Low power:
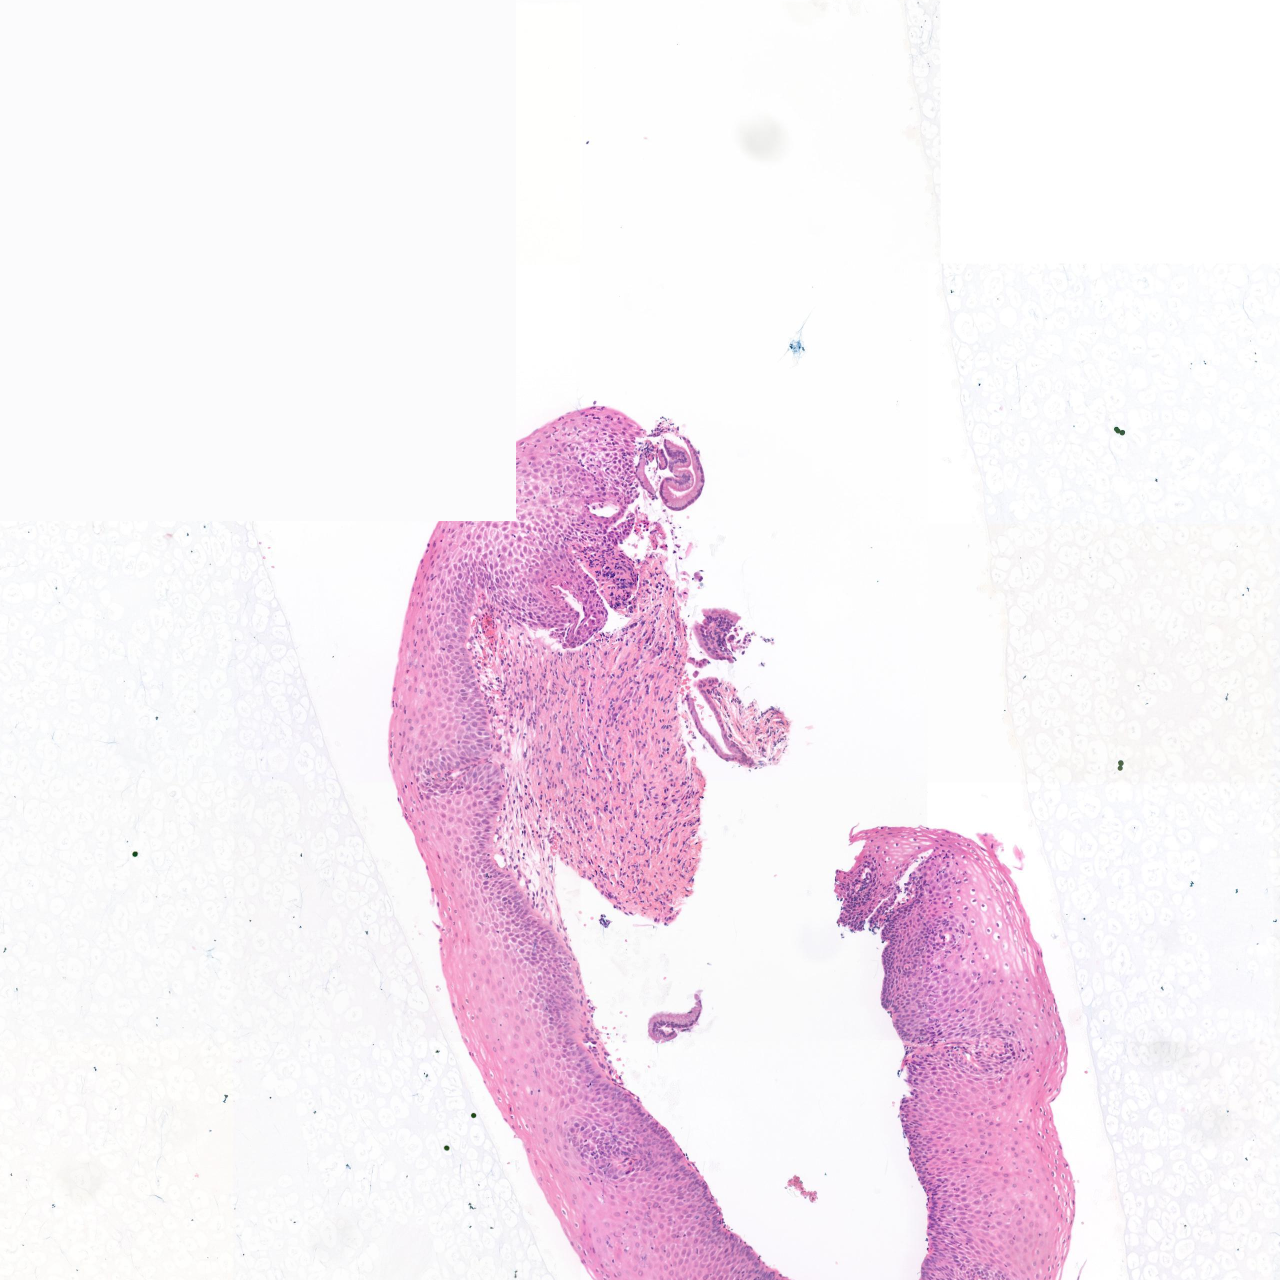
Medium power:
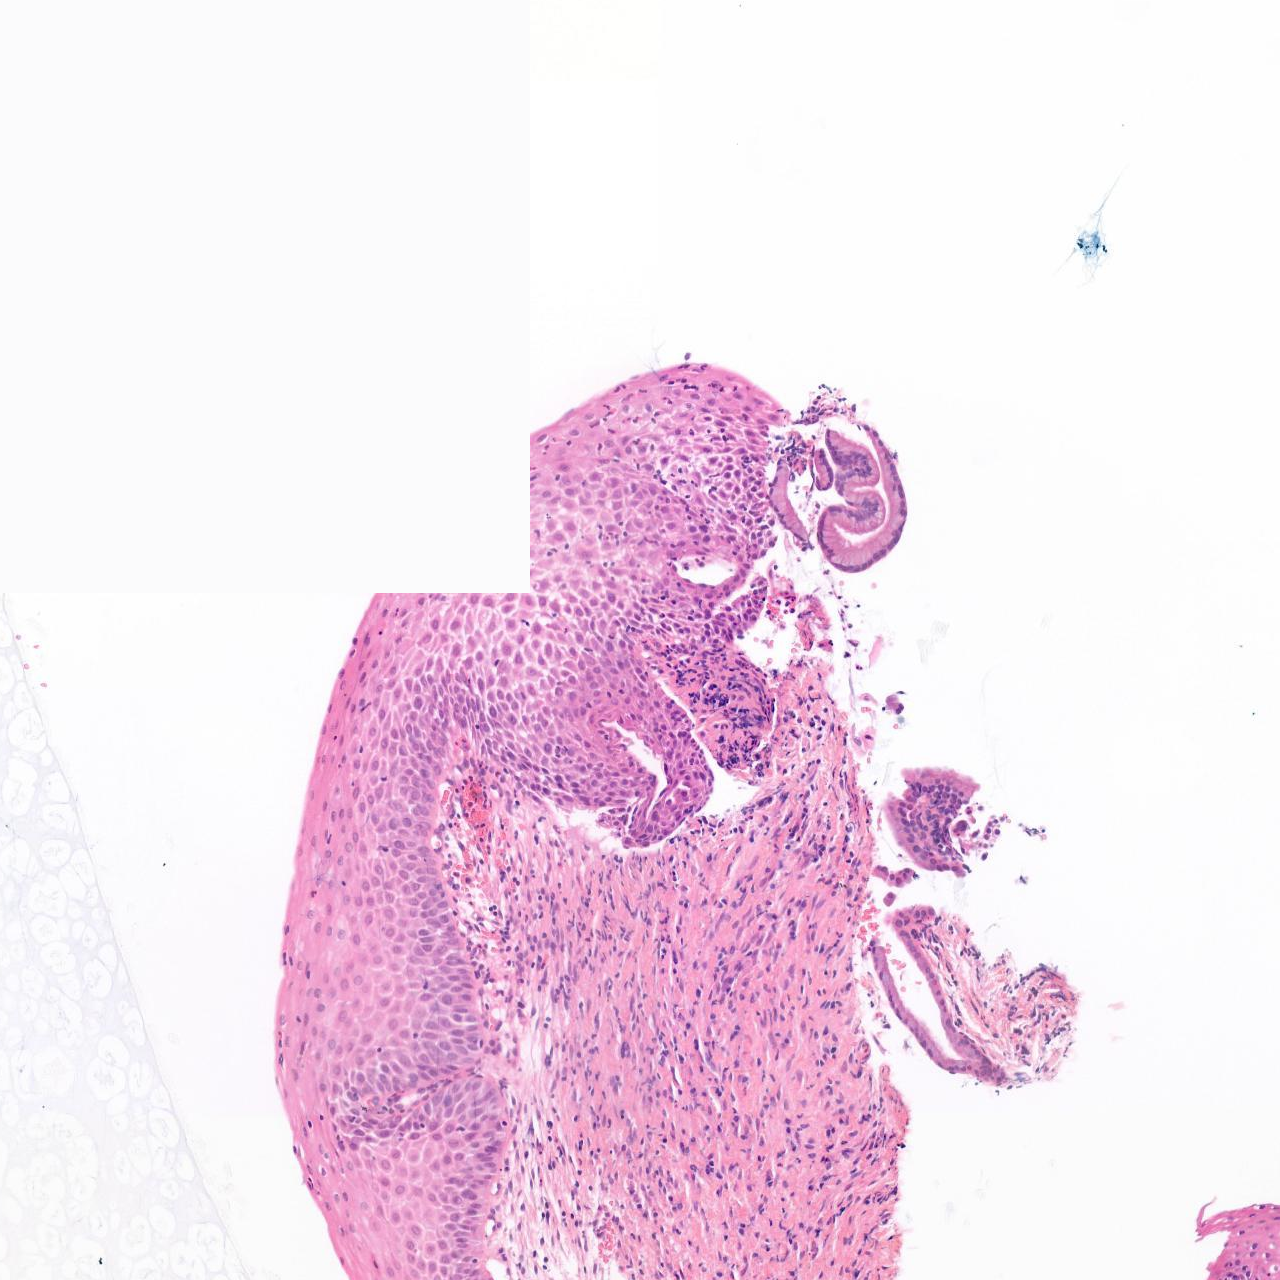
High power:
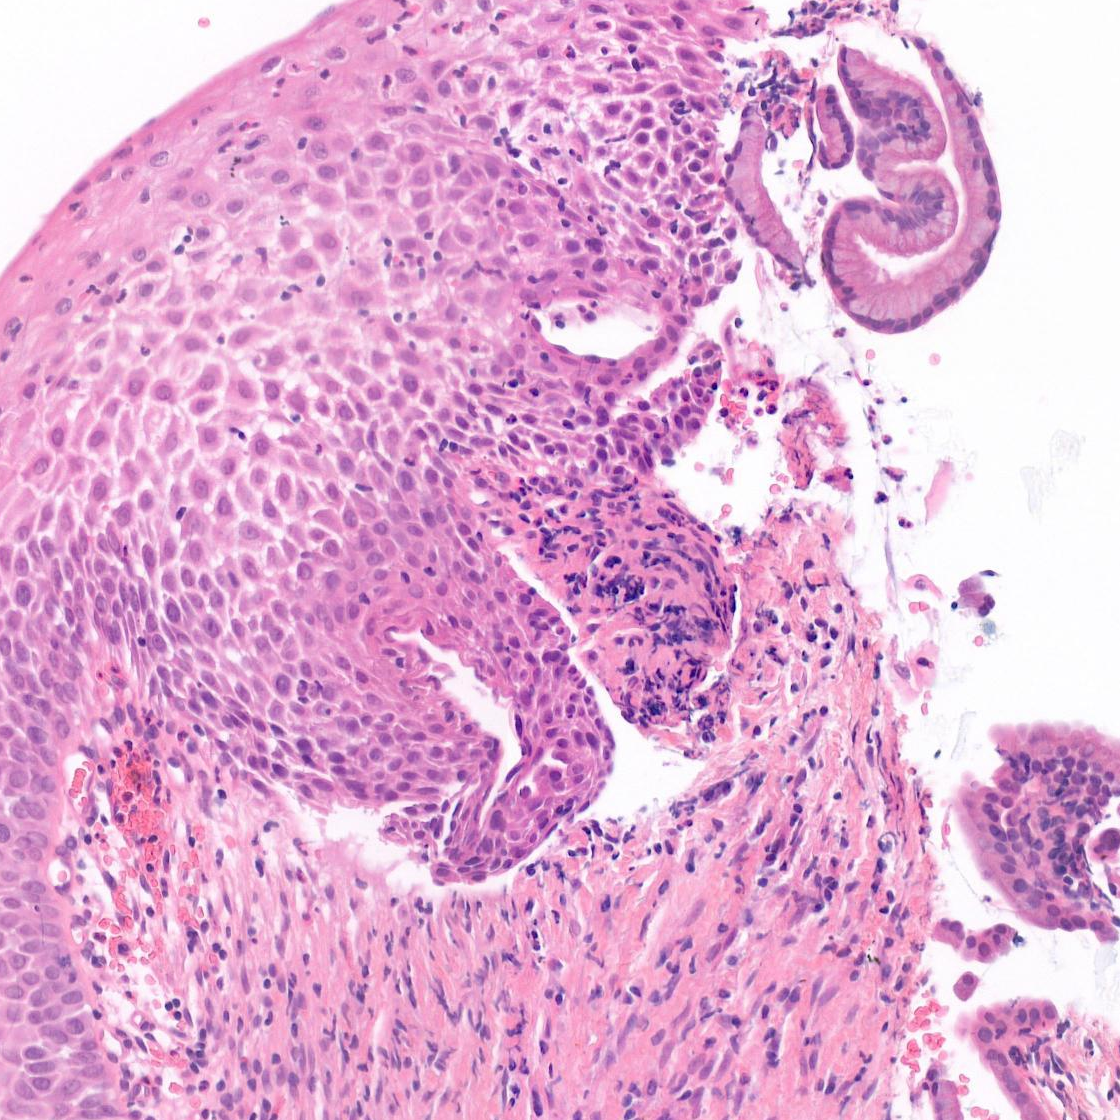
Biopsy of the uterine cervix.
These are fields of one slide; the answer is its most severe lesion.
Slide grade: benign.